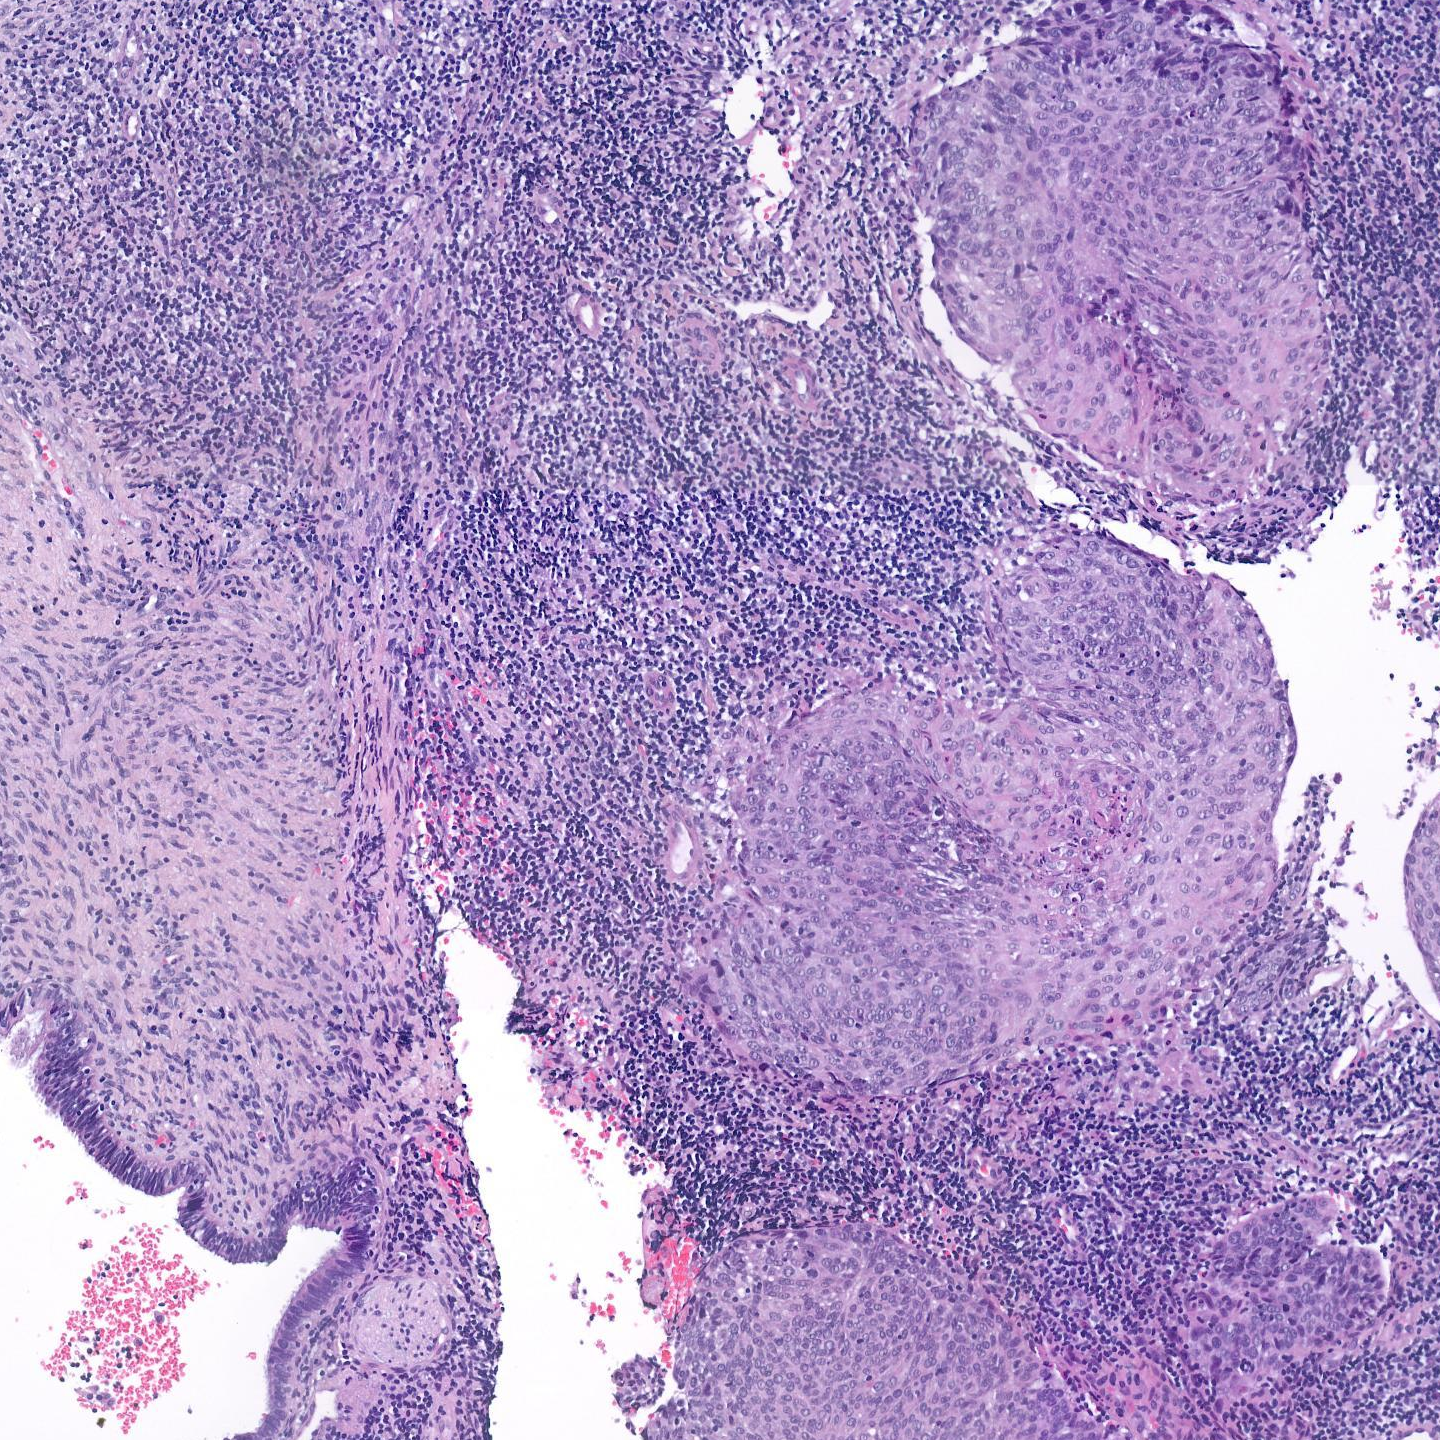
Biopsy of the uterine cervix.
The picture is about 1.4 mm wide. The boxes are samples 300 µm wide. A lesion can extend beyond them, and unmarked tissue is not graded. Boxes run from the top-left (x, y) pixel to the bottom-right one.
Invasive squamous carcinoma: (560, 715) to (869, 1025)